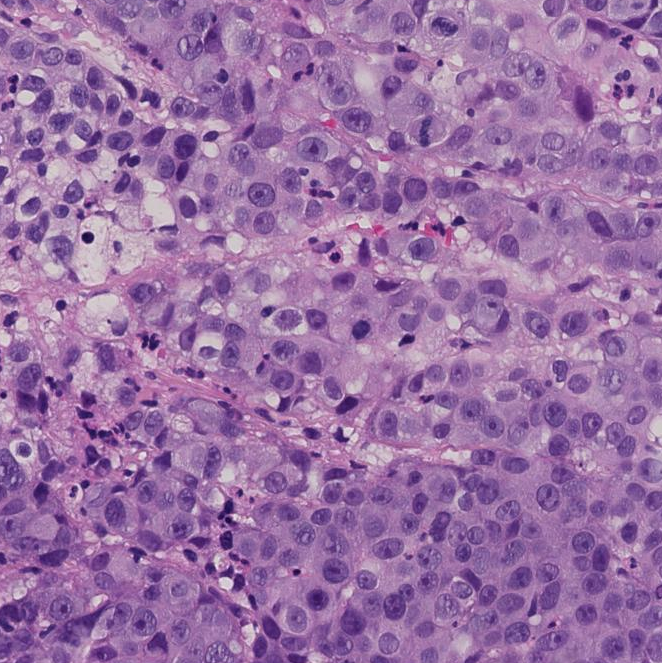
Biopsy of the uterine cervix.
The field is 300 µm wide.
Invasive squamous carcinoma.